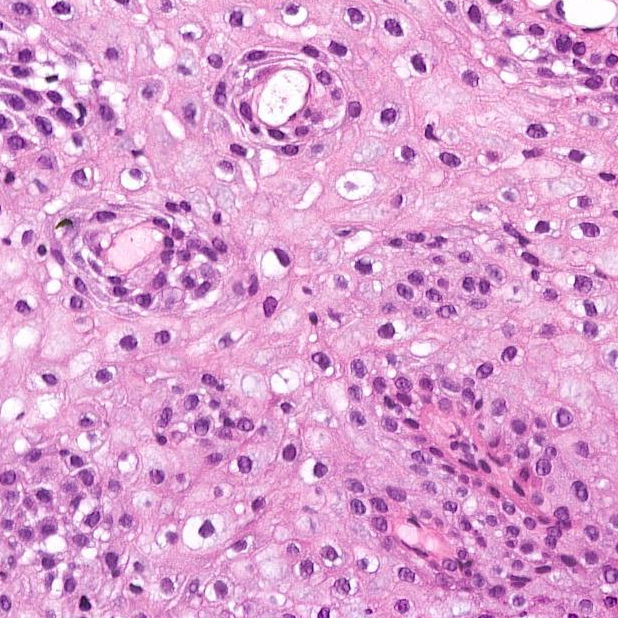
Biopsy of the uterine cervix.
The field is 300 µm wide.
Benign.